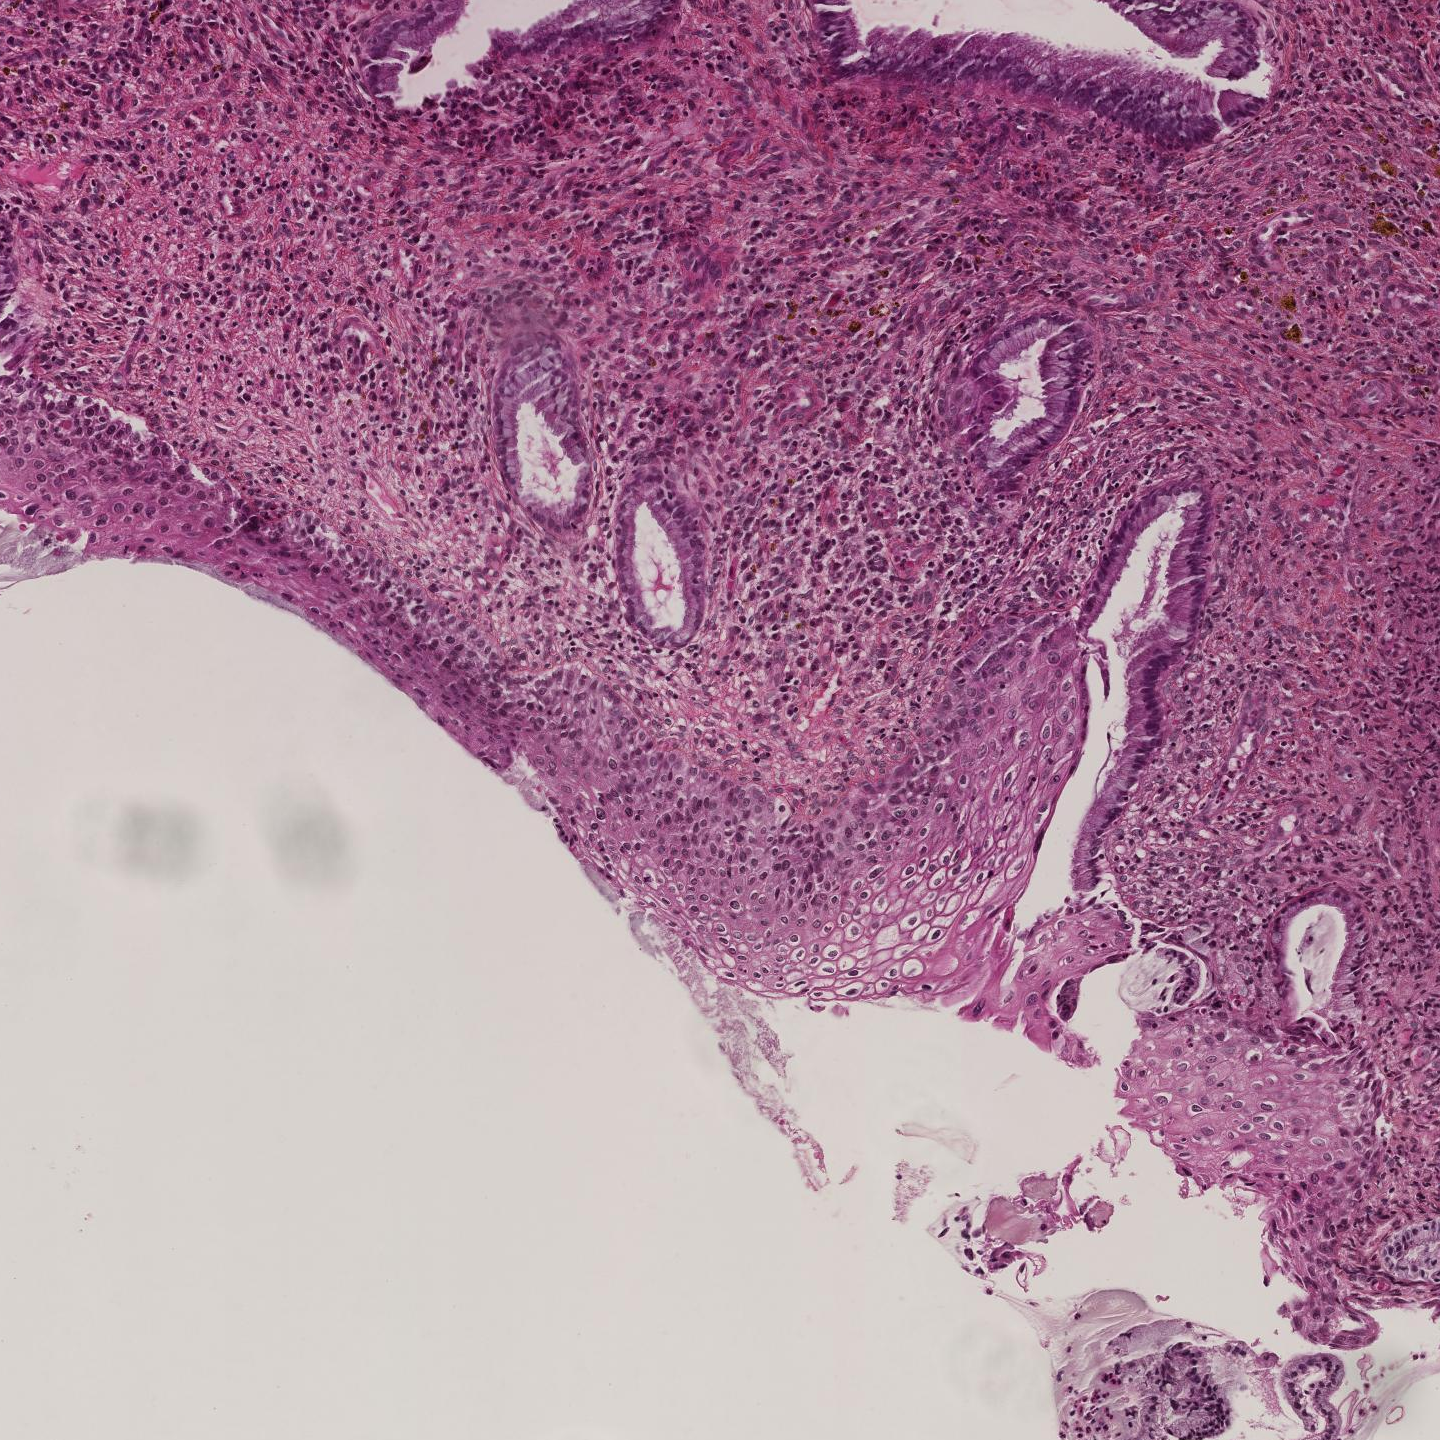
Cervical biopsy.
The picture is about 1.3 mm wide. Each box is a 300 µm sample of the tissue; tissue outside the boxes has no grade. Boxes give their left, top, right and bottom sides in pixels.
Low-grade squamous intraepithelial lesion: left=0, top=259, right=255, bottom=590; left=691, top=694, right=1022, bottom=1025; left=1146, top=956, right=1440, bottom=1287